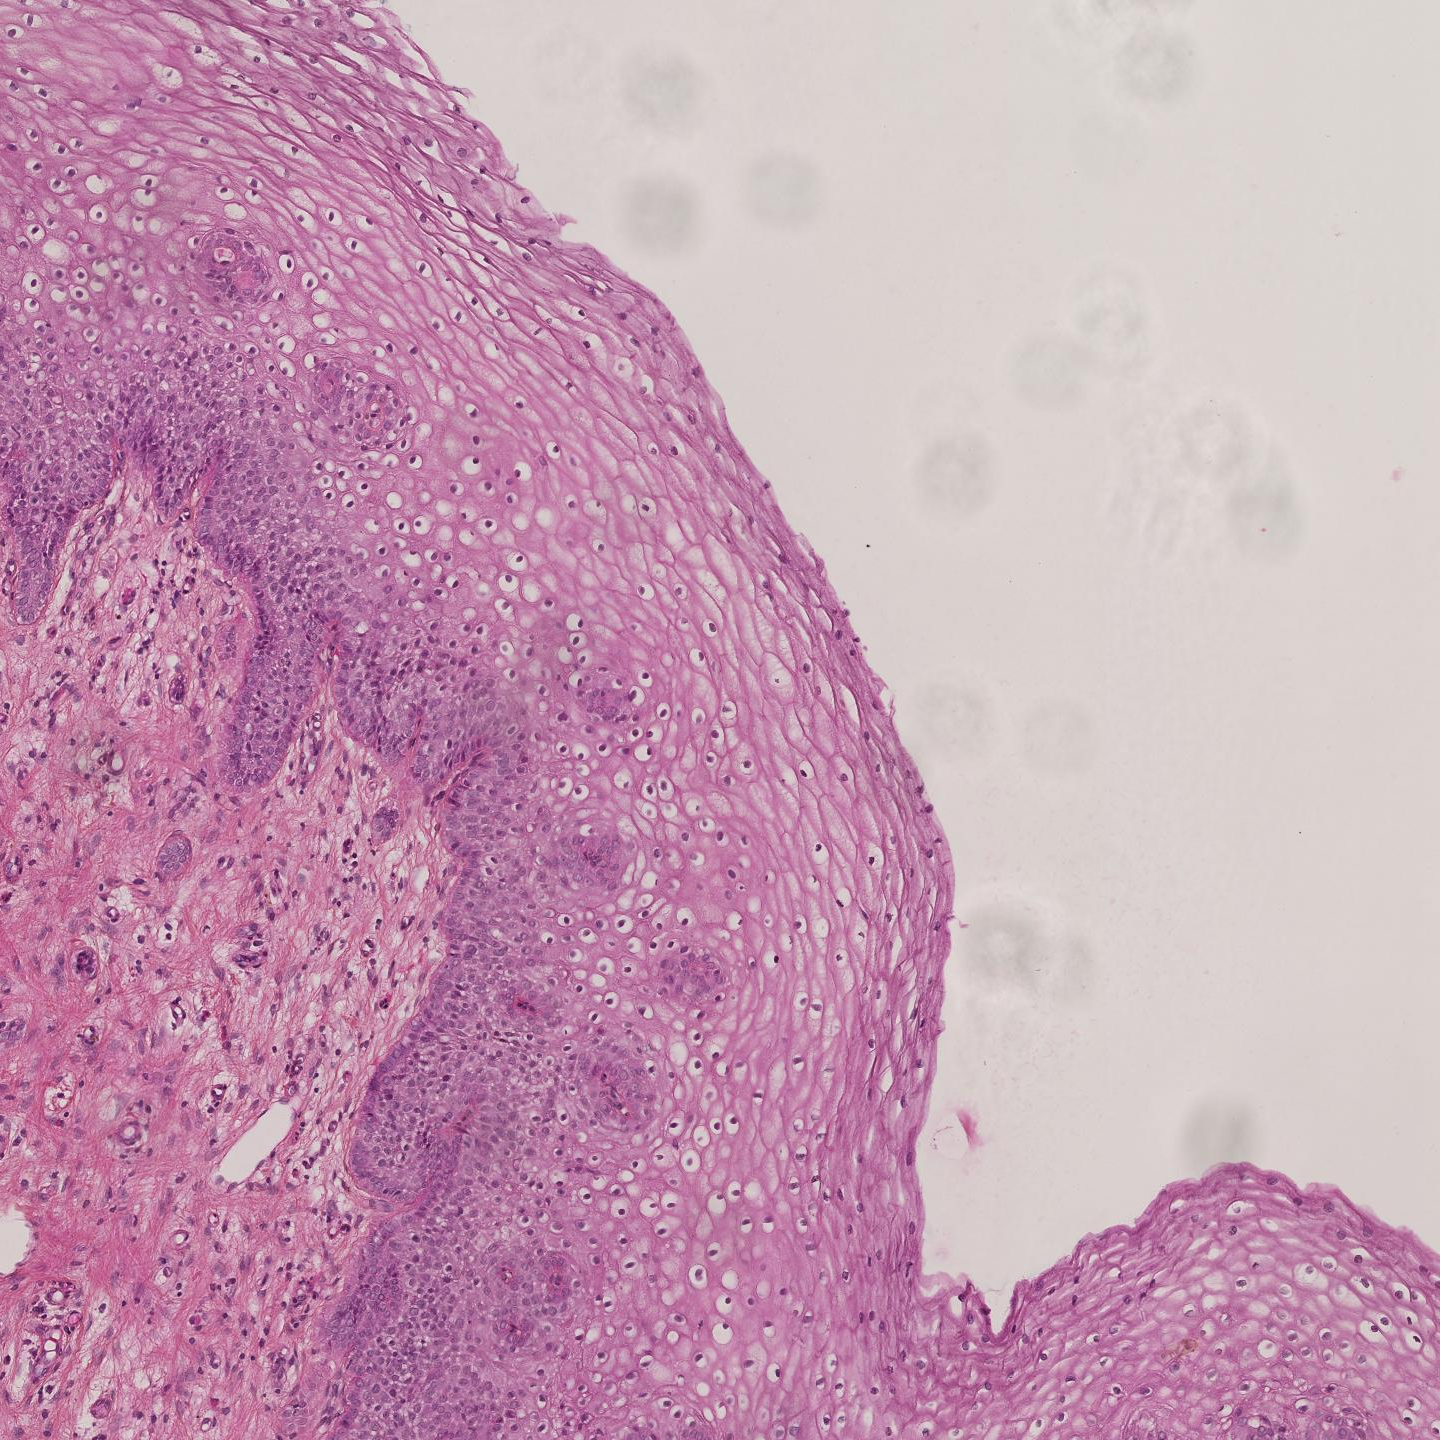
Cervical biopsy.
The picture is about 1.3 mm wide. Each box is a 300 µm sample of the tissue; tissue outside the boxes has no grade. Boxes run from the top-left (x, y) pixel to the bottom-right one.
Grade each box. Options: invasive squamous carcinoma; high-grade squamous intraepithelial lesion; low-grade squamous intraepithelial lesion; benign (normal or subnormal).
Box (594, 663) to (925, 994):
Benign (normal or subnormal).
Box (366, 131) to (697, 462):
Benign (normal or subnormal).